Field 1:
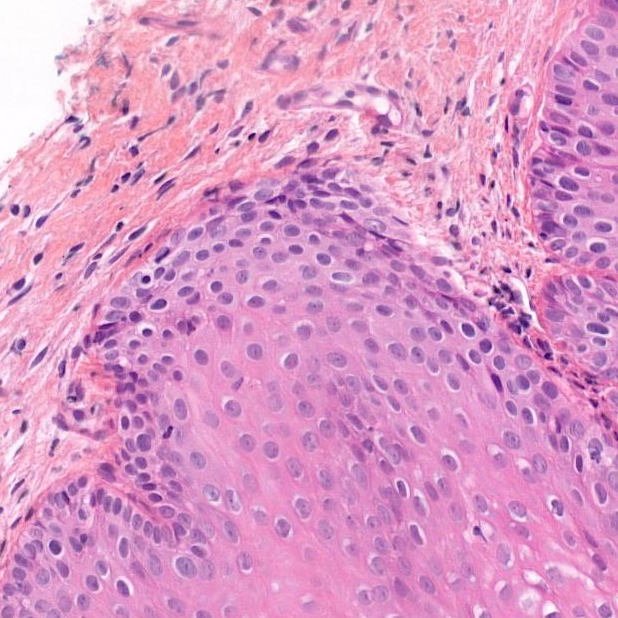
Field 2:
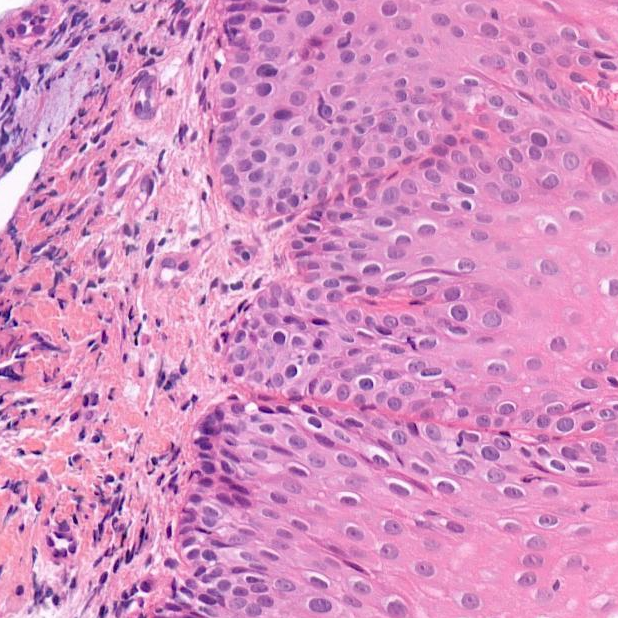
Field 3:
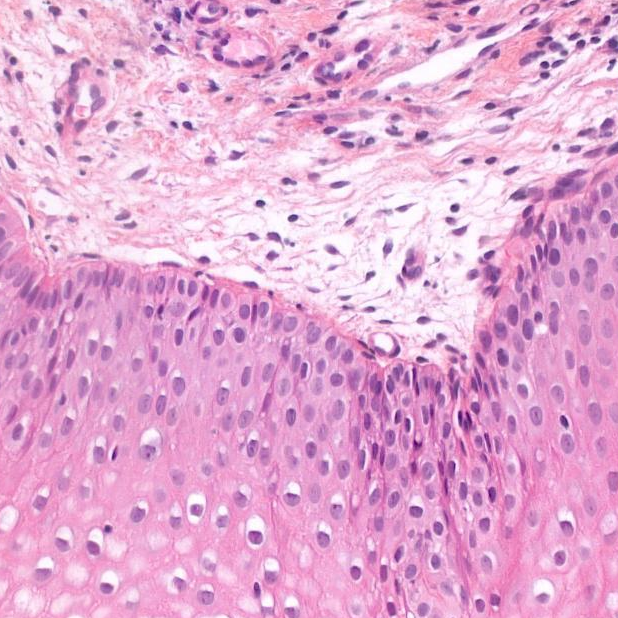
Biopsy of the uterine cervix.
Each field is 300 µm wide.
Field 1: benign (normal or subnormal).
Field 2: benign (normal or subnormal).
Field 3: benign (normal or subnormal).